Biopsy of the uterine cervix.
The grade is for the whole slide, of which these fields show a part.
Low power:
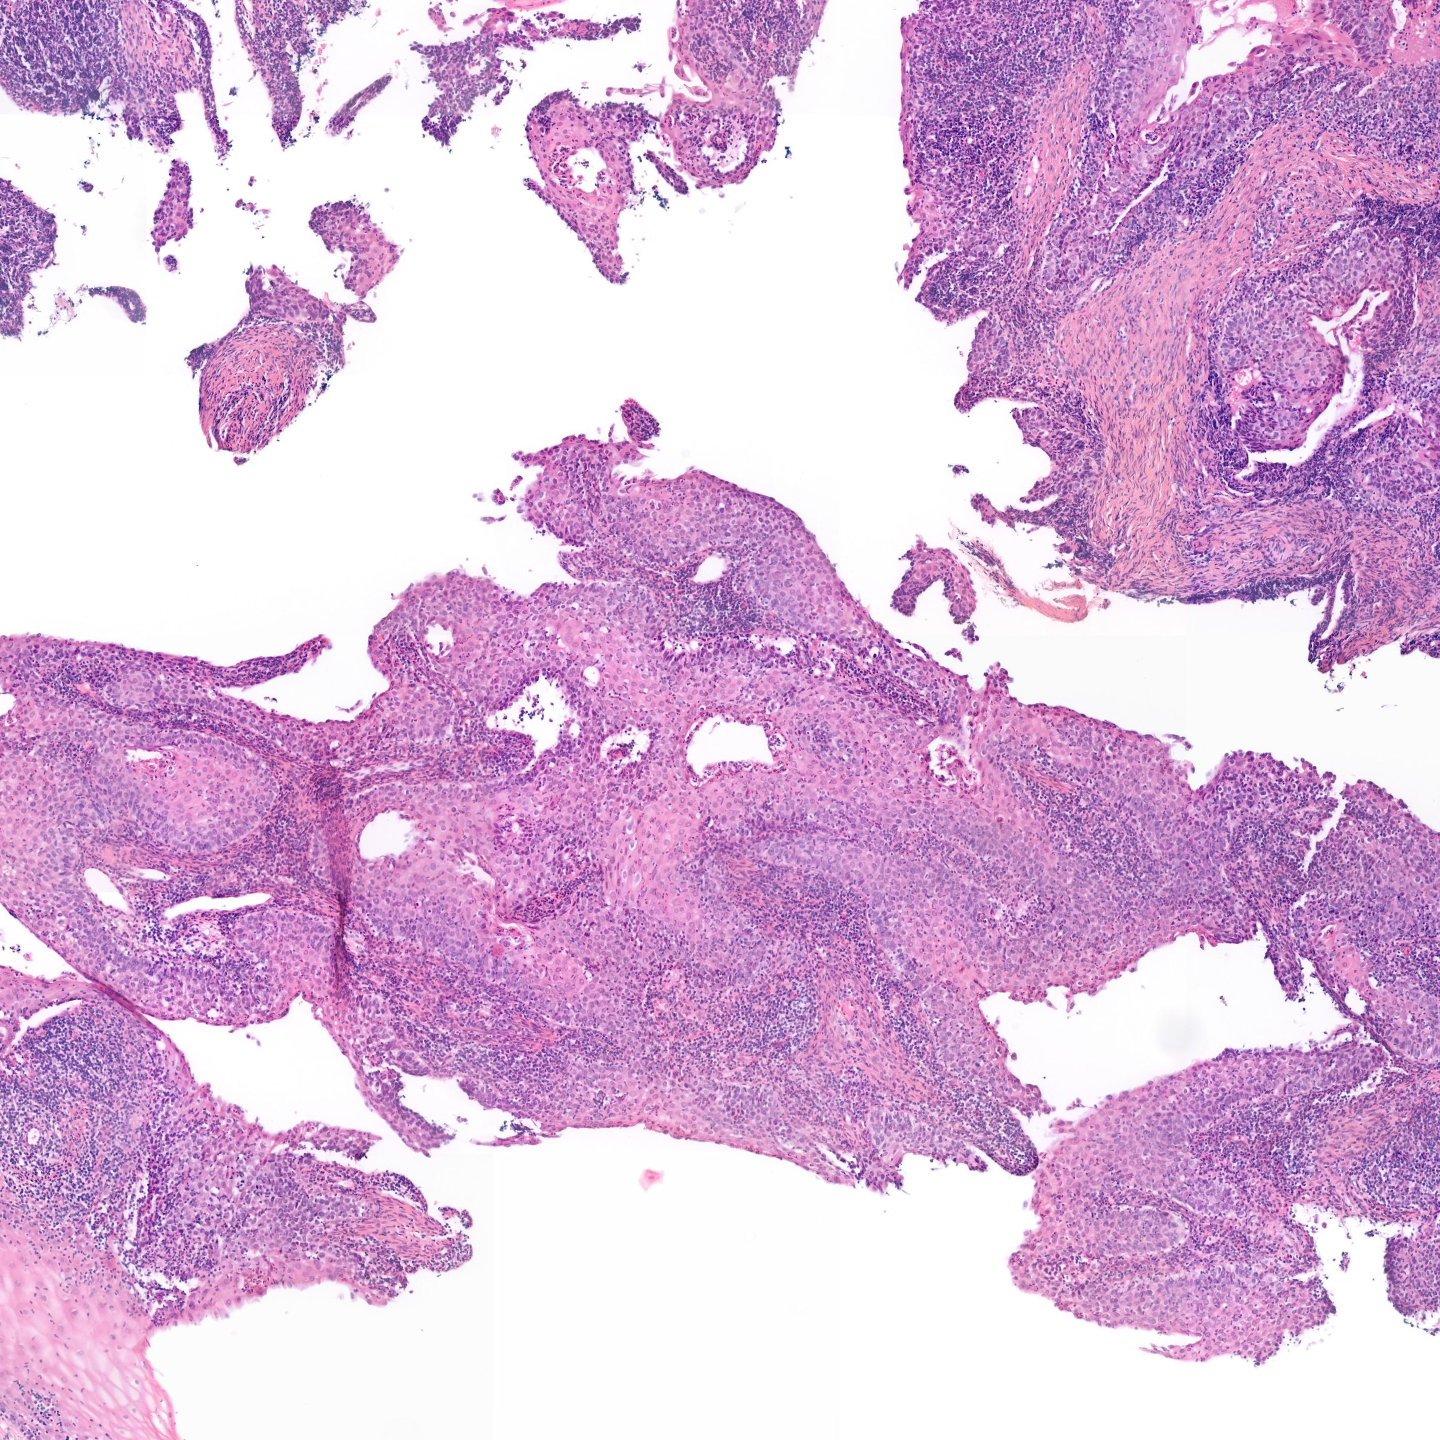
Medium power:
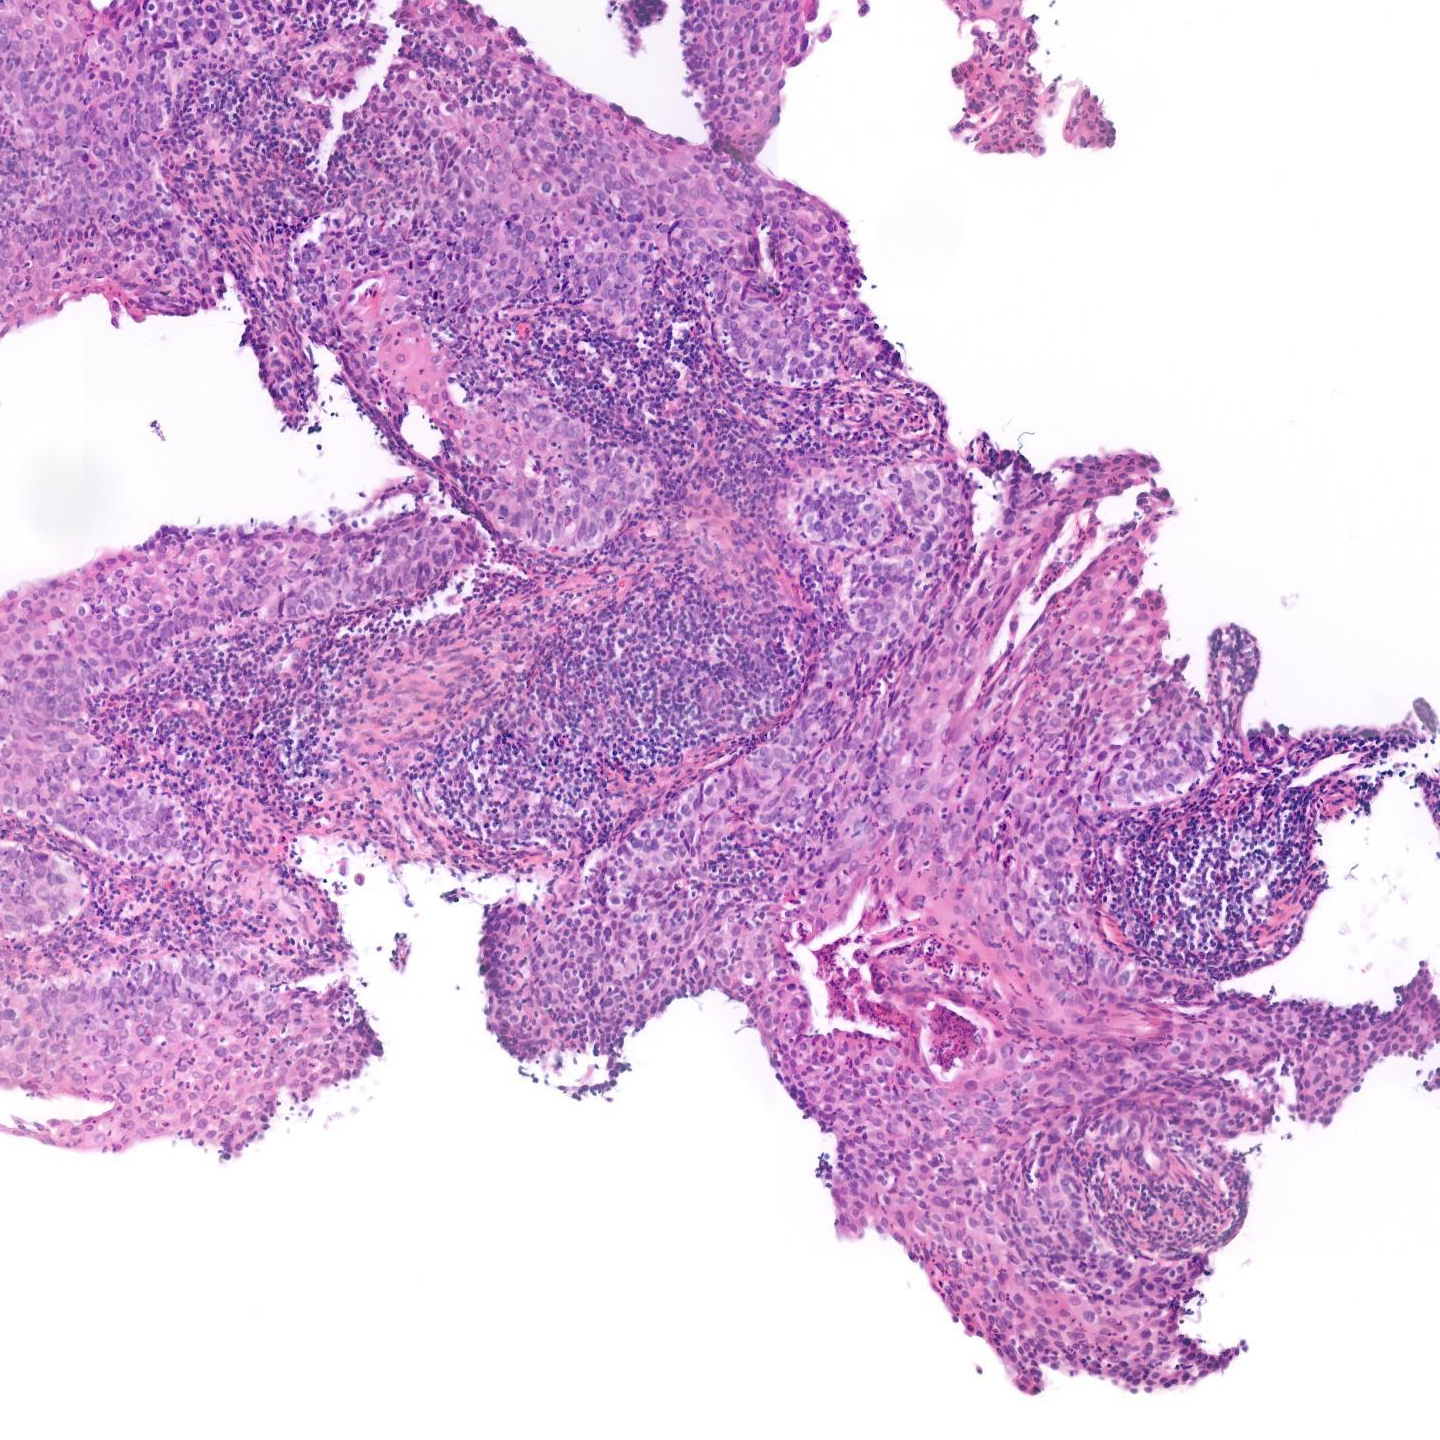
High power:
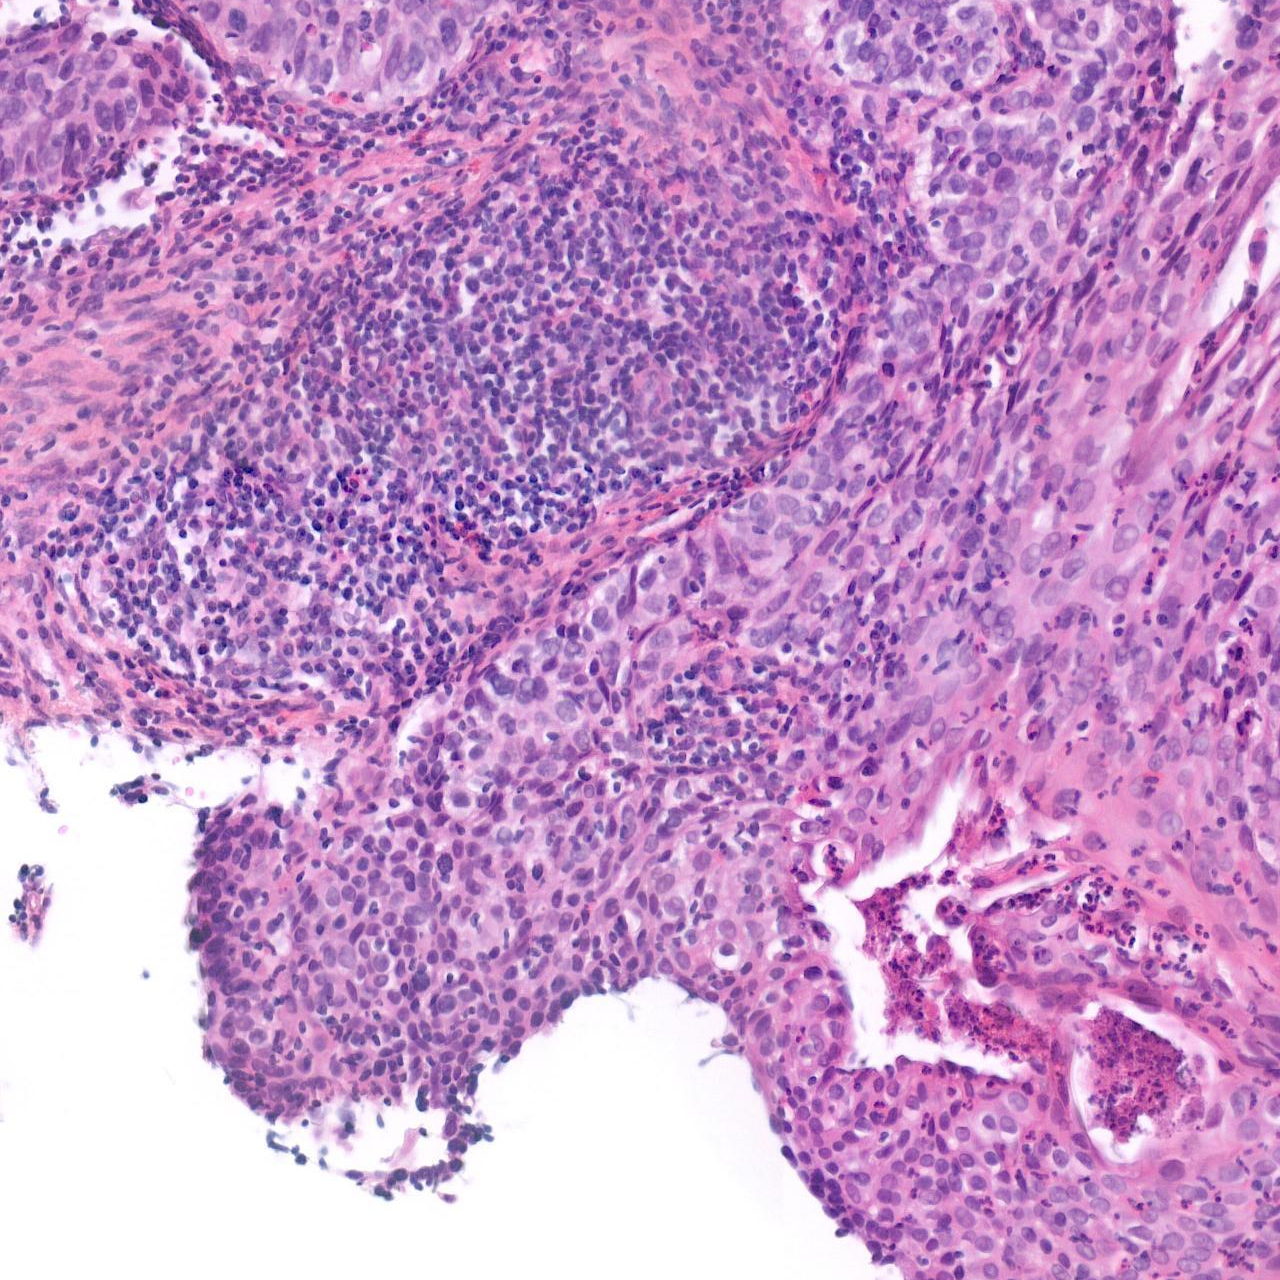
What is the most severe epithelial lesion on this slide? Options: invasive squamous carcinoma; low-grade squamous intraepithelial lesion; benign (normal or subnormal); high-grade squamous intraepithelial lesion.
Invasive squamous carcinoma.